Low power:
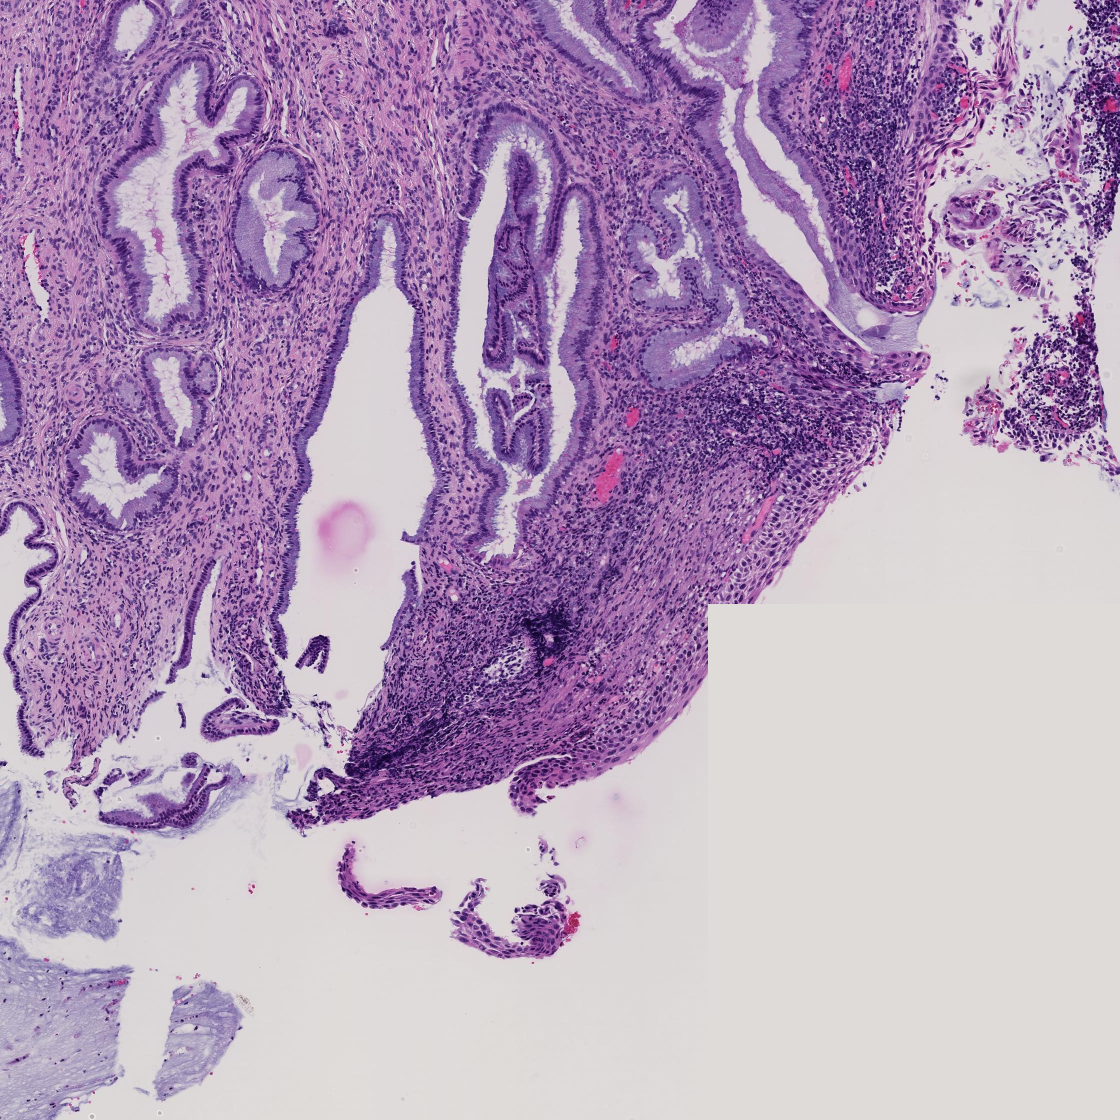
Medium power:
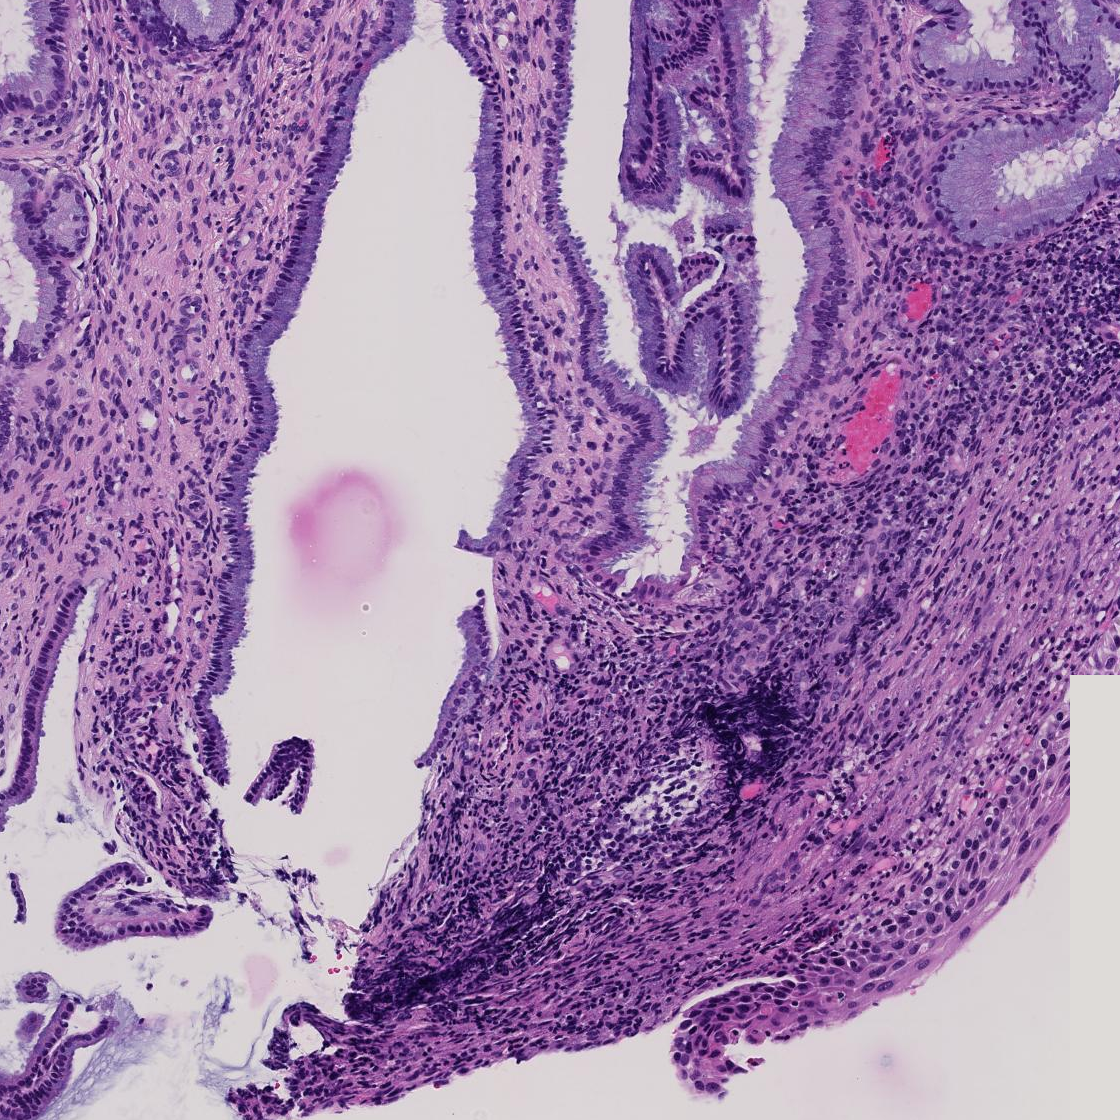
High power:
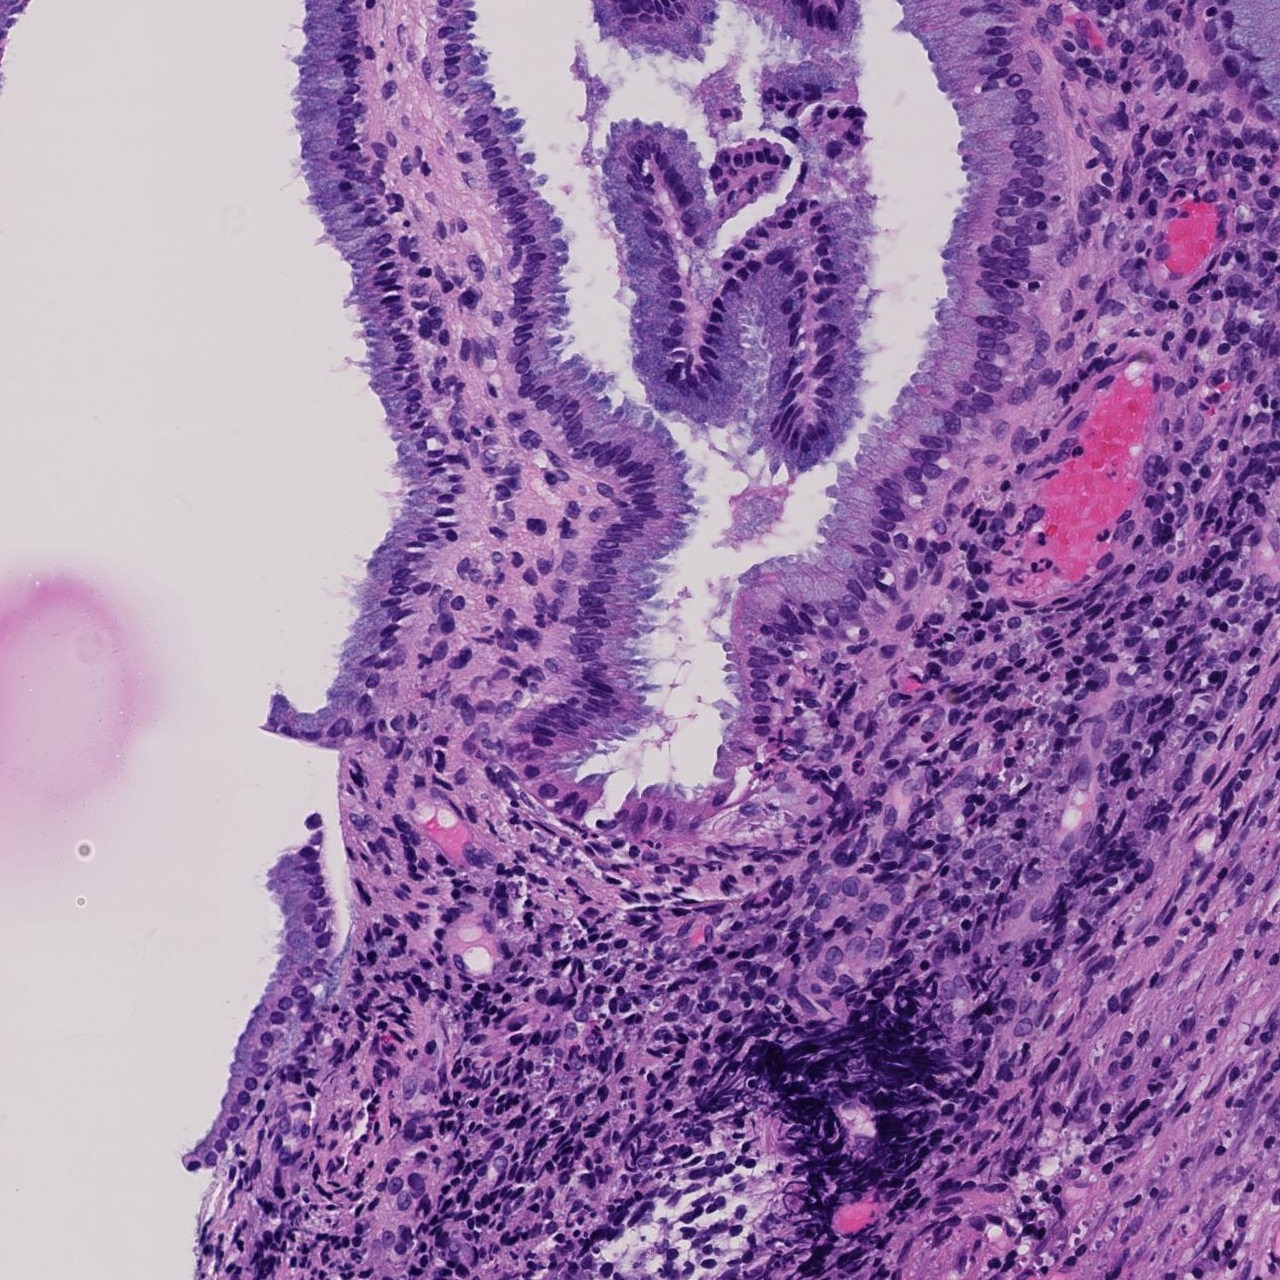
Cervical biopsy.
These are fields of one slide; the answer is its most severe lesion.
Slide grade: benign (normal or subnormal).